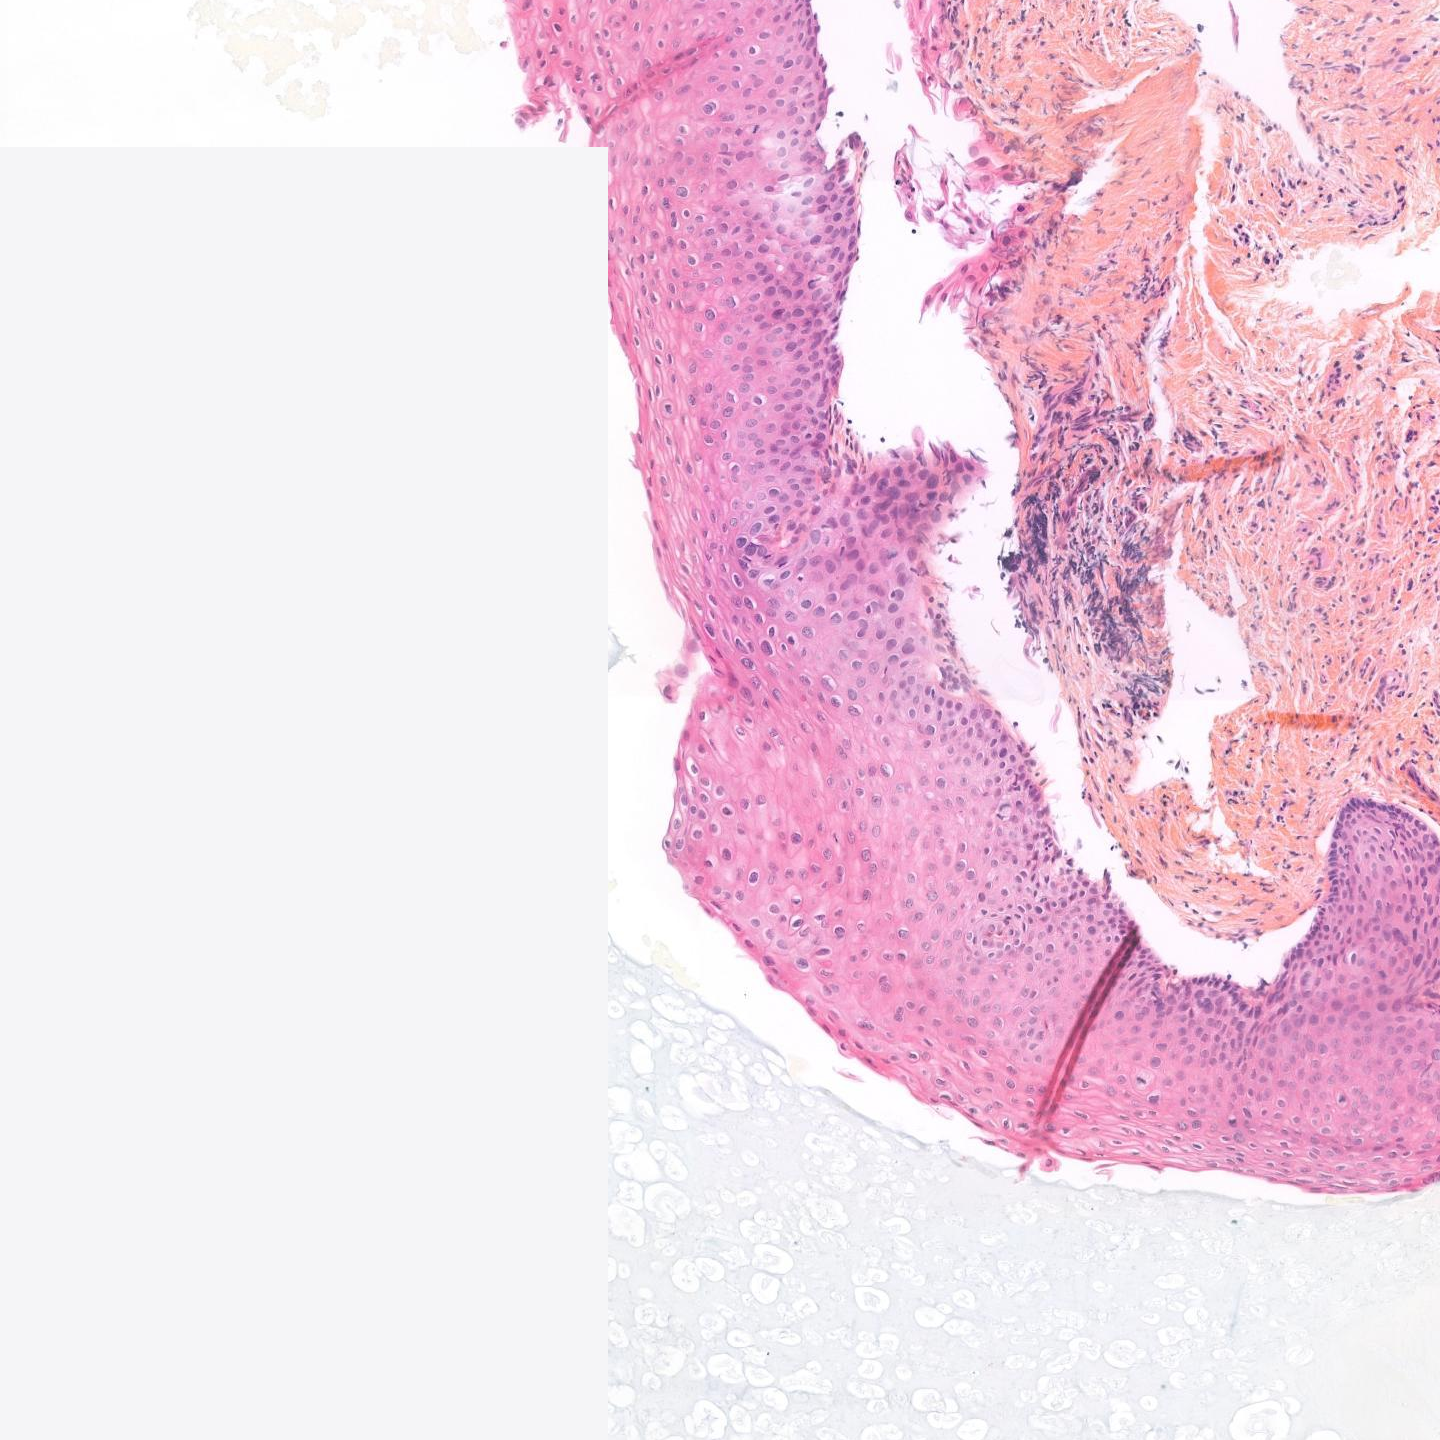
Cervical biopsy.
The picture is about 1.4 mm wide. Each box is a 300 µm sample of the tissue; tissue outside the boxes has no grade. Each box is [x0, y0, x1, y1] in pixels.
Low-grade squamous intraepithelial lesion: [694, 129, 1003, 438]; [799, 536, 1108, 845]; [1111, 847, 1420, 1156]